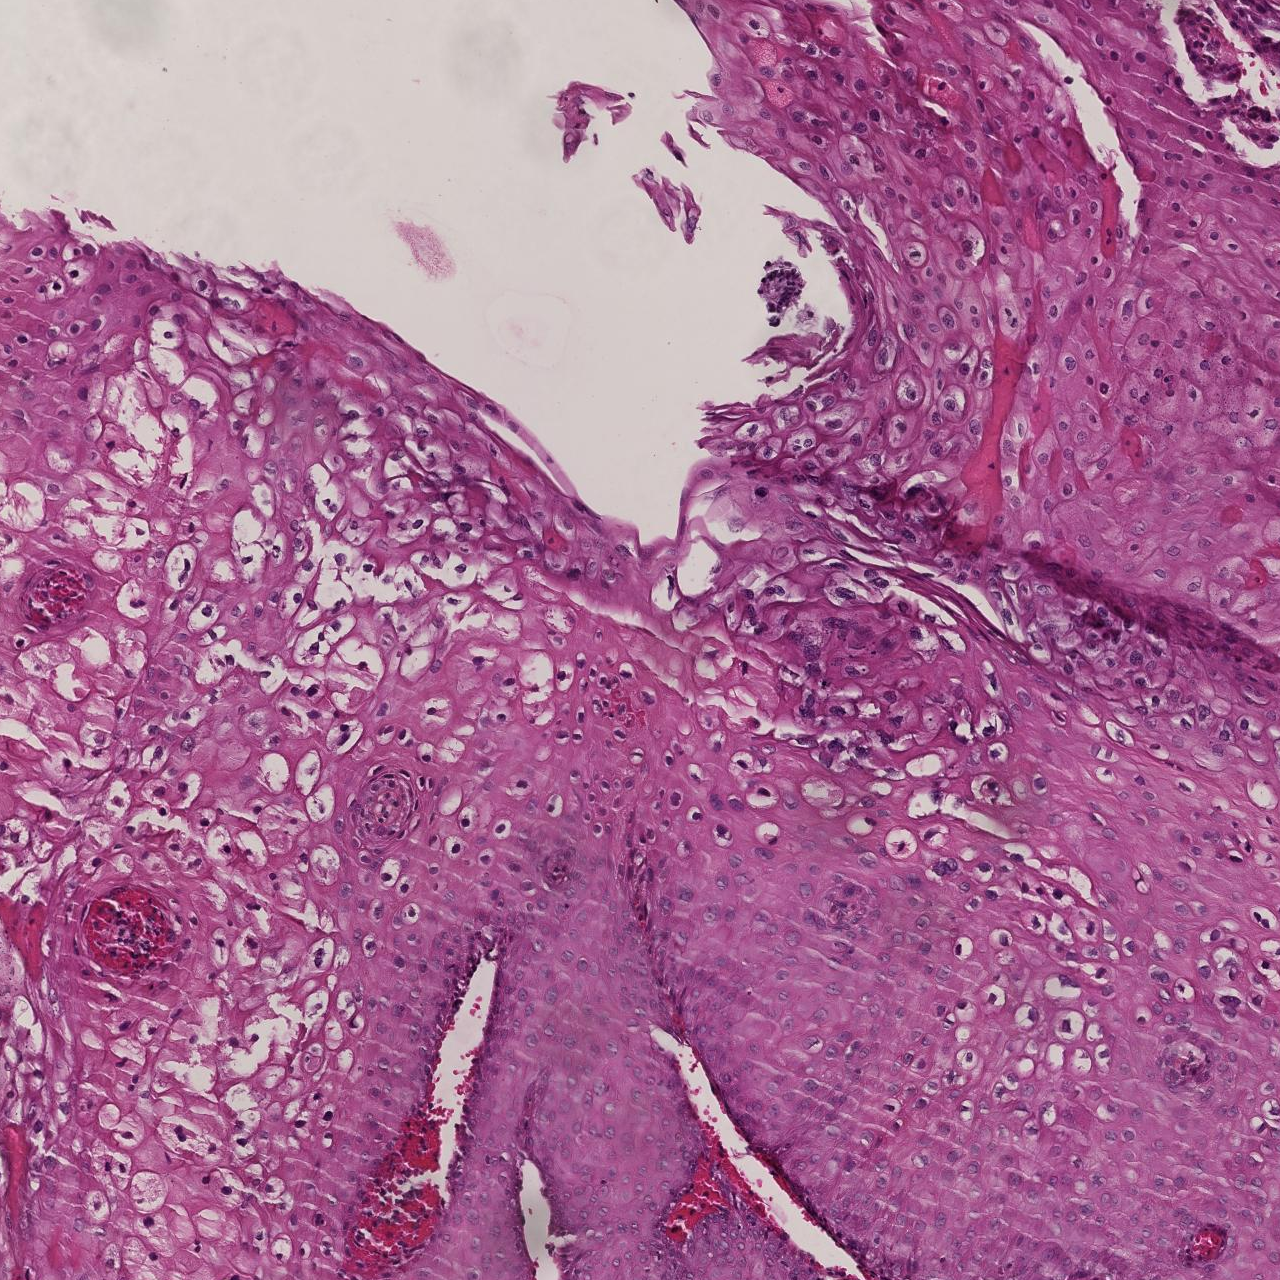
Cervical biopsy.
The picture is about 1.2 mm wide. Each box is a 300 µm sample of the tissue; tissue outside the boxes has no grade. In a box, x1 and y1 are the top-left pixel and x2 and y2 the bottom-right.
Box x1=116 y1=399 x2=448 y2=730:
LSIL (low-grade squamous intraepithelial lesion).
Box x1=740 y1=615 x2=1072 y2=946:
LSIL (low-grade squamous intraepithelial lesion).
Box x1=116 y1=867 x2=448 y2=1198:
LSIL (low-grade squamous intraepithelial lesion).
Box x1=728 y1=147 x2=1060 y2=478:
LSIL (low-grade squamous intraepithelial lesion).